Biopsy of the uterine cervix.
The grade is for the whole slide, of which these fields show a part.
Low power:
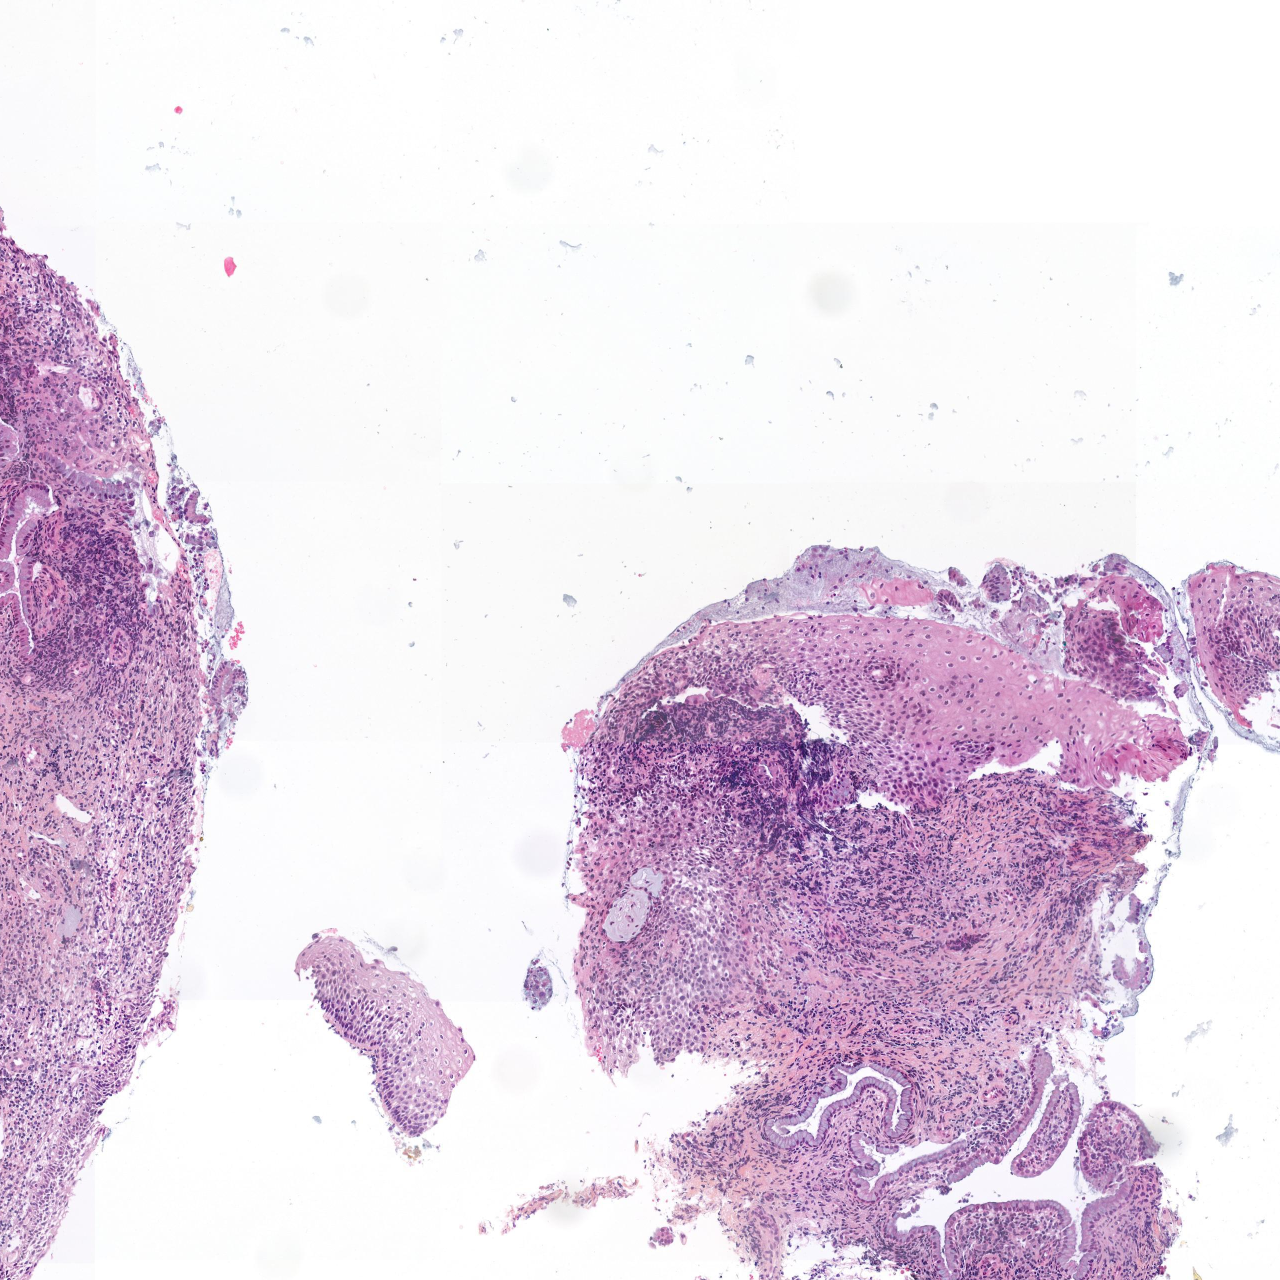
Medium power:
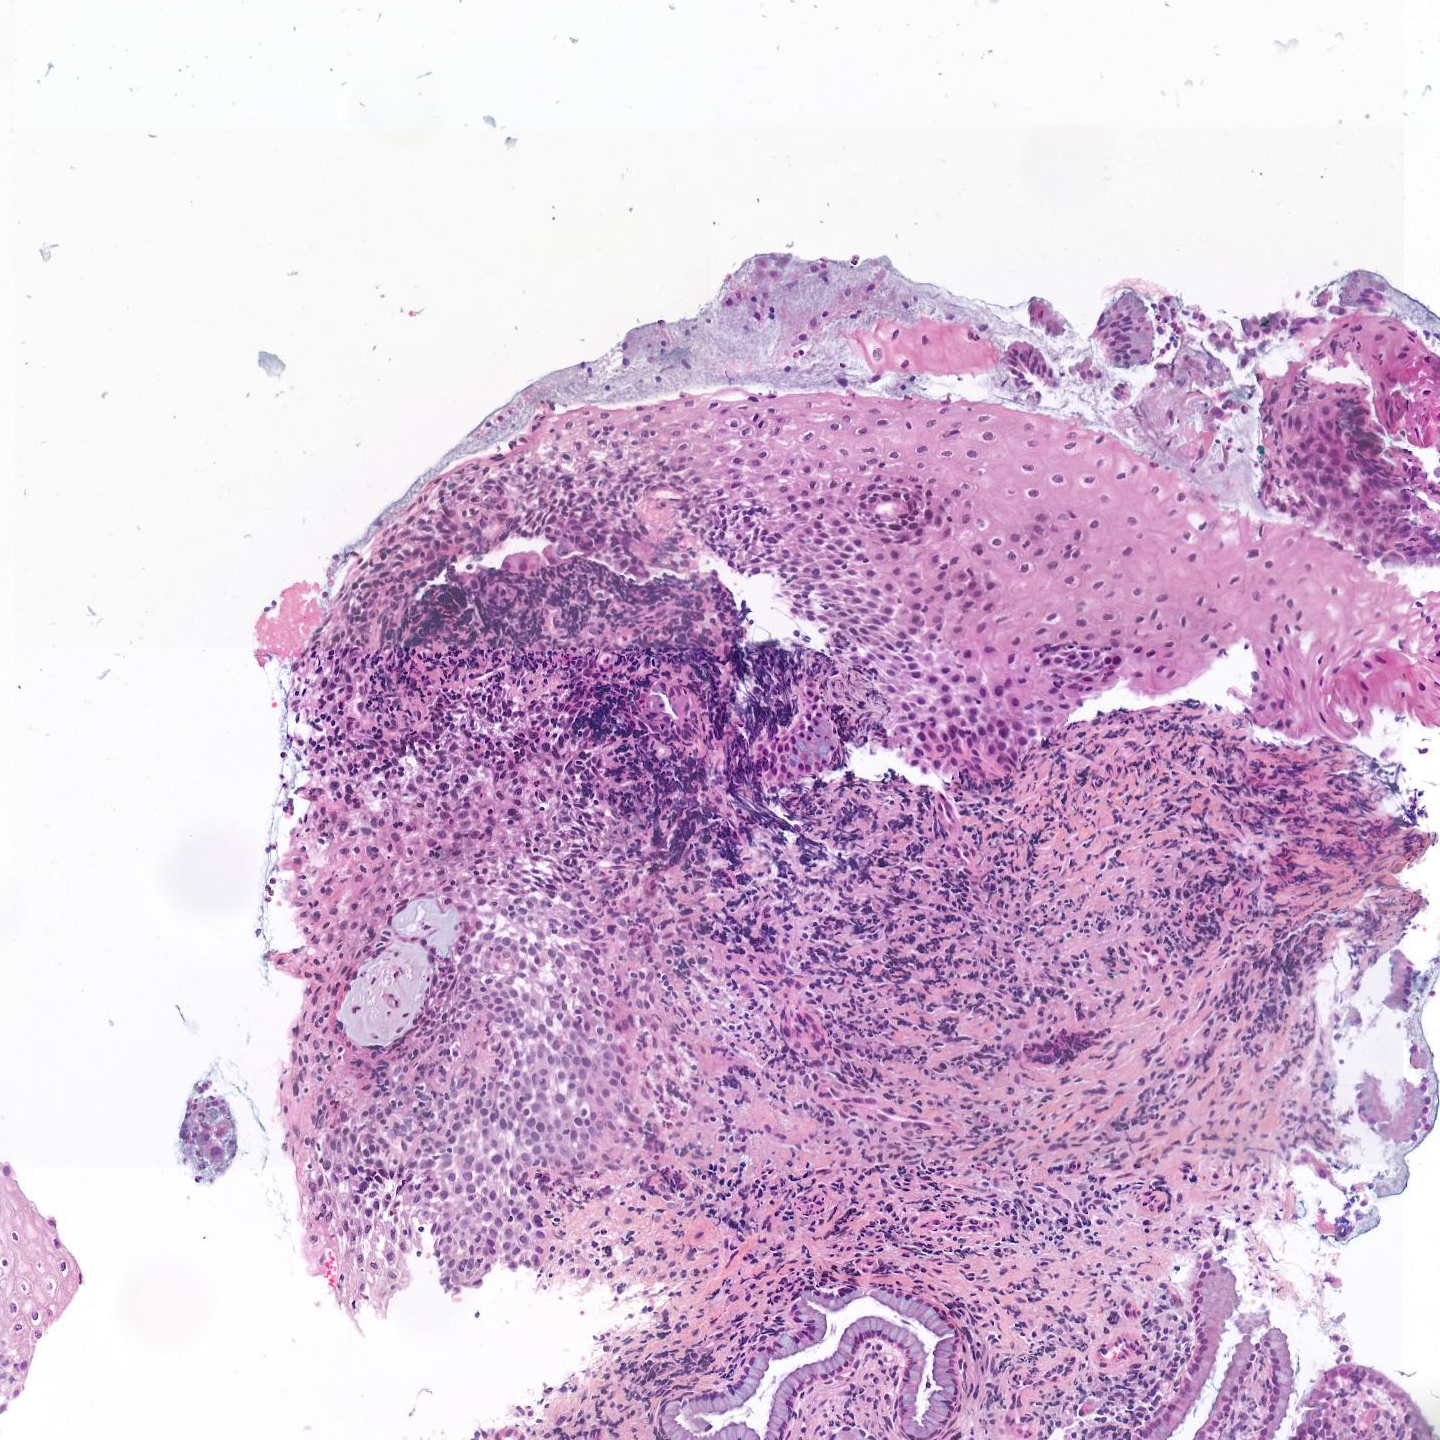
HSIL (high-grade squamous intraepithelial lesion).